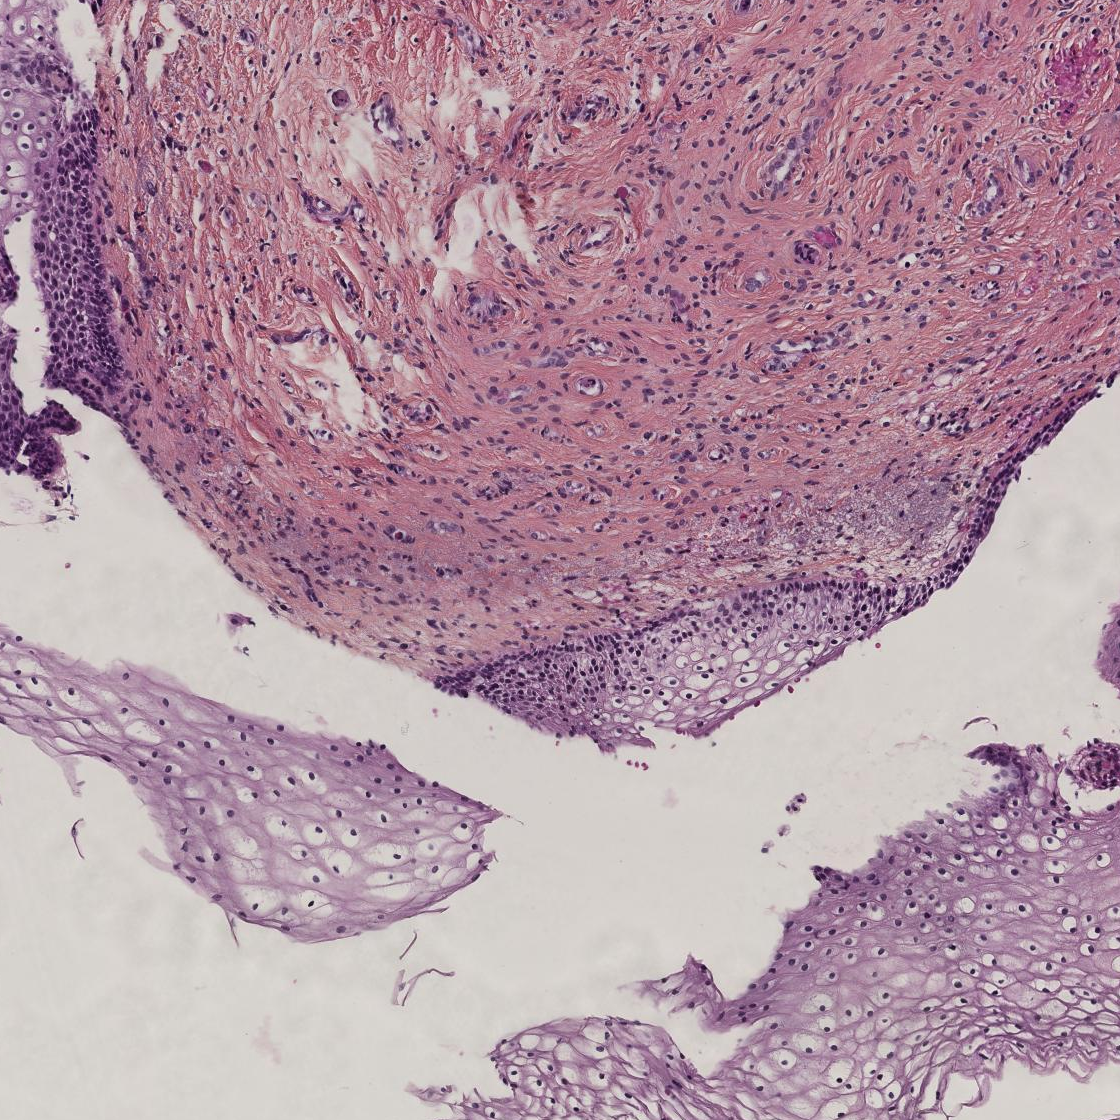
Cervical biopsy.
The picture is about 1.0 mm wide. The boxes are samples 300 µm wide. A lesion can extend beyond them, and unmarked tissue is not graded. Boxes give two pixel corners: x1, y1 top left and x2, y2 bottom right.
Benign: x1=545 y1=487 x2=877 y2=818